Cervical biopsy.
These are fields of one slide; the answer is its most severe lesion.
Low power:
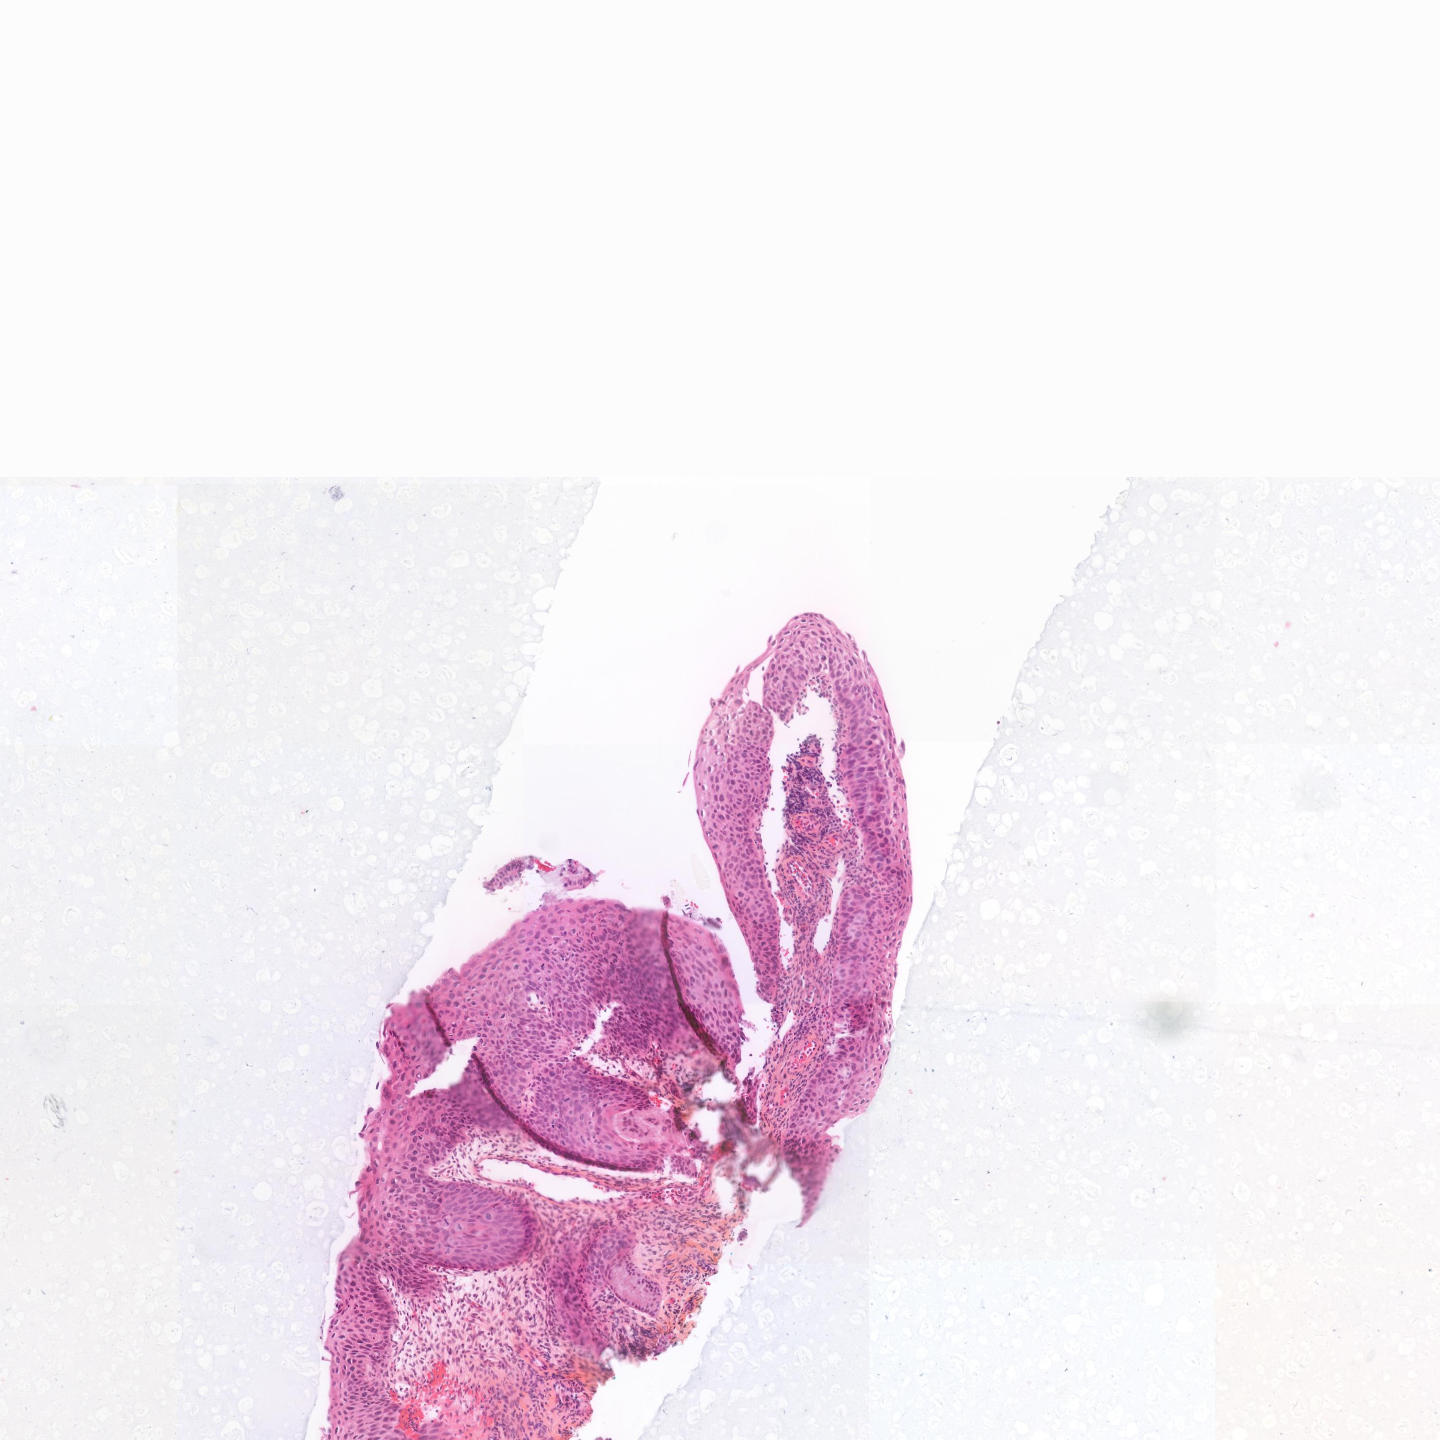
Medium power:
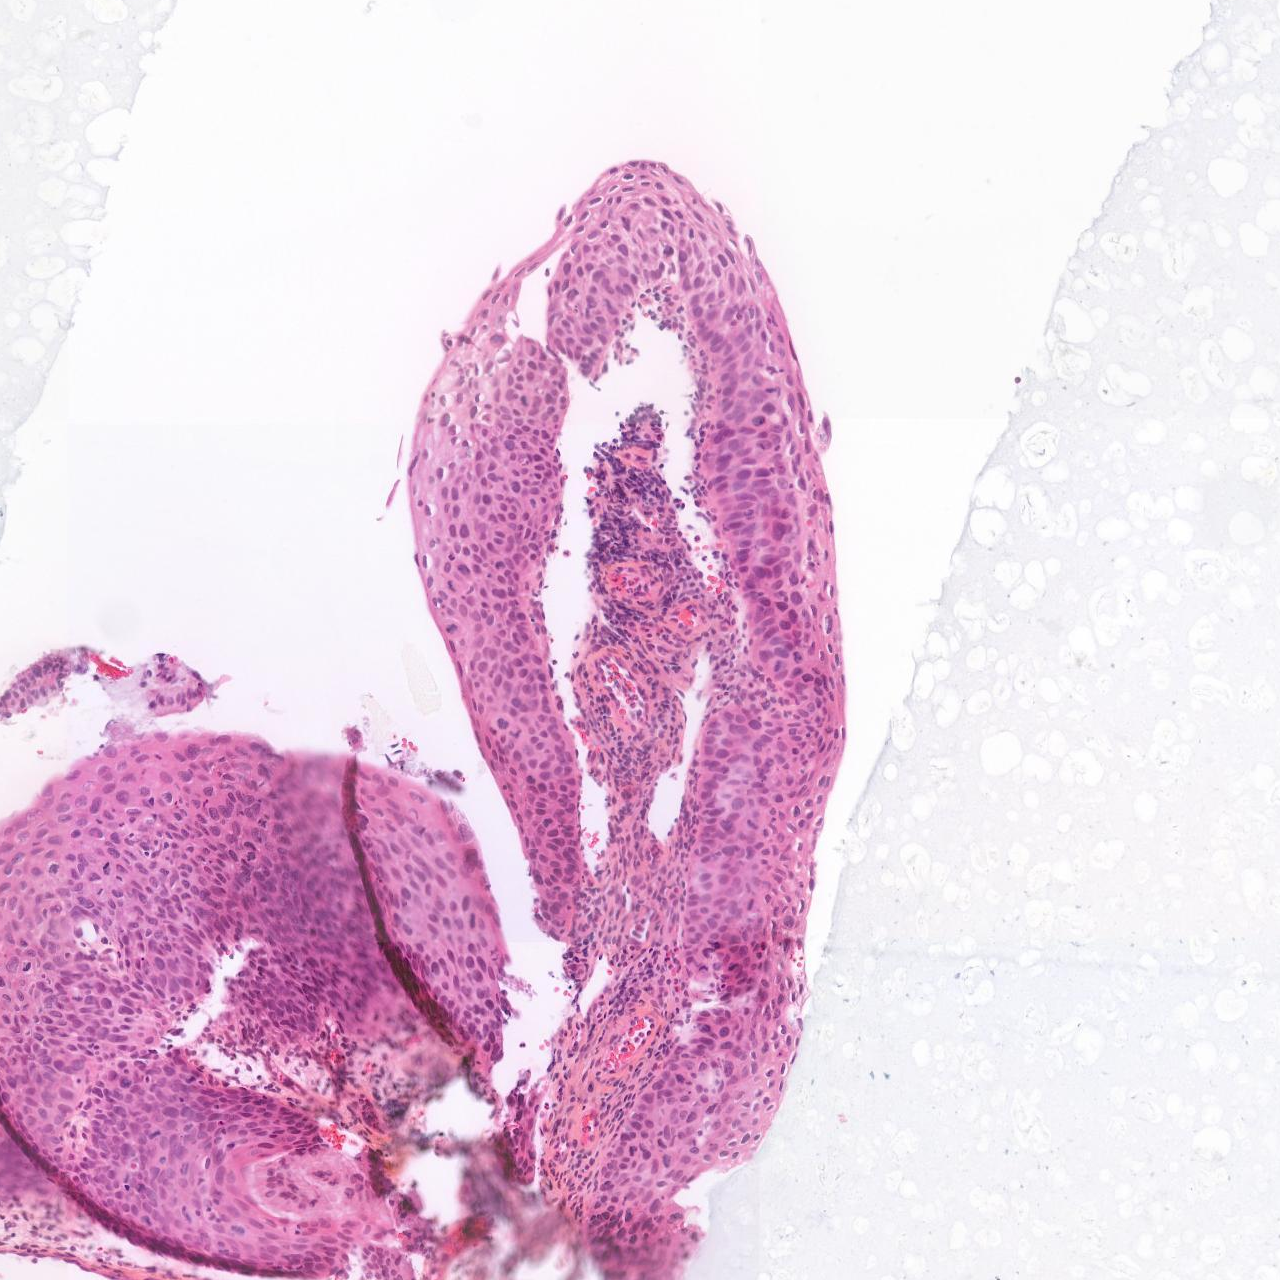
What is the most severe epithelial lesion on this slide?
Most severe finding on the slide: high-grade squamous intraepithelial lesion.